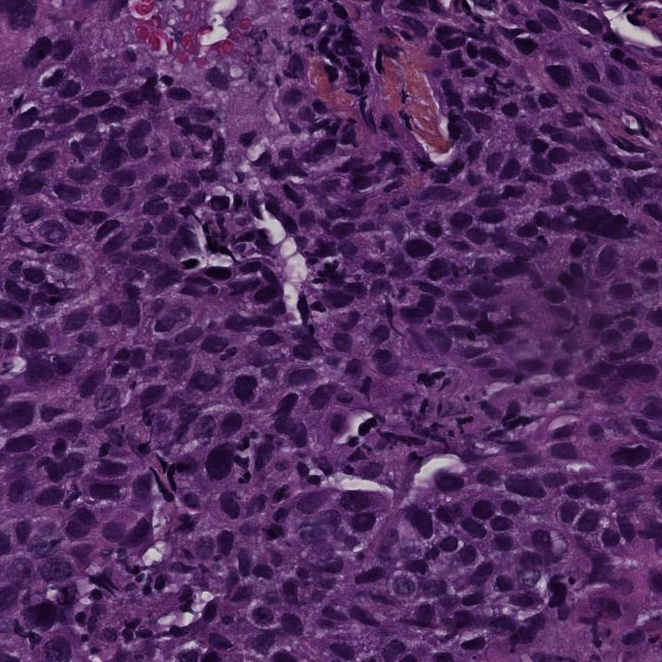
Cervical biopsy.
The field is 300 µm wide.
Invasive squamous carcinoma.